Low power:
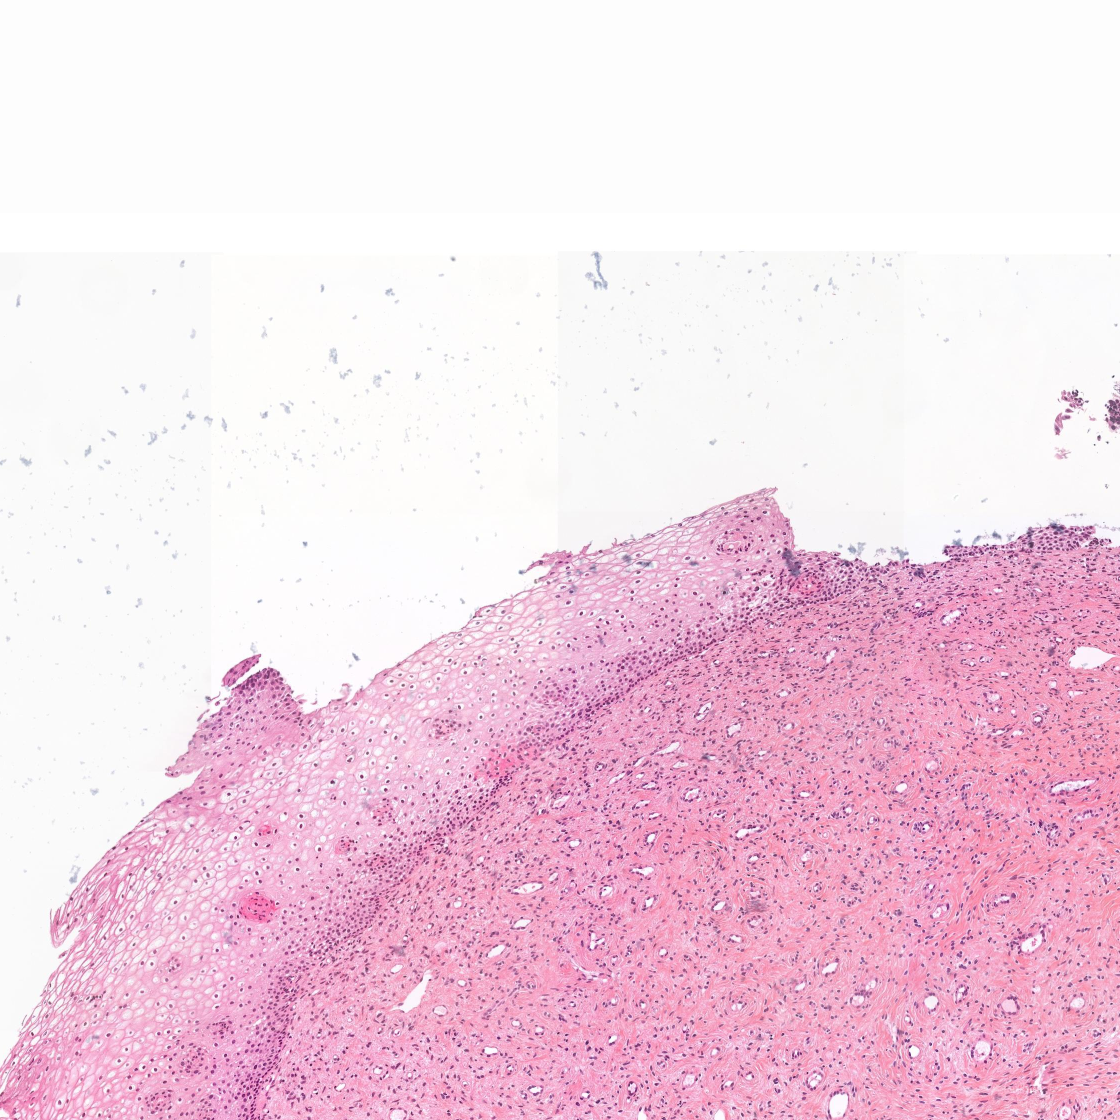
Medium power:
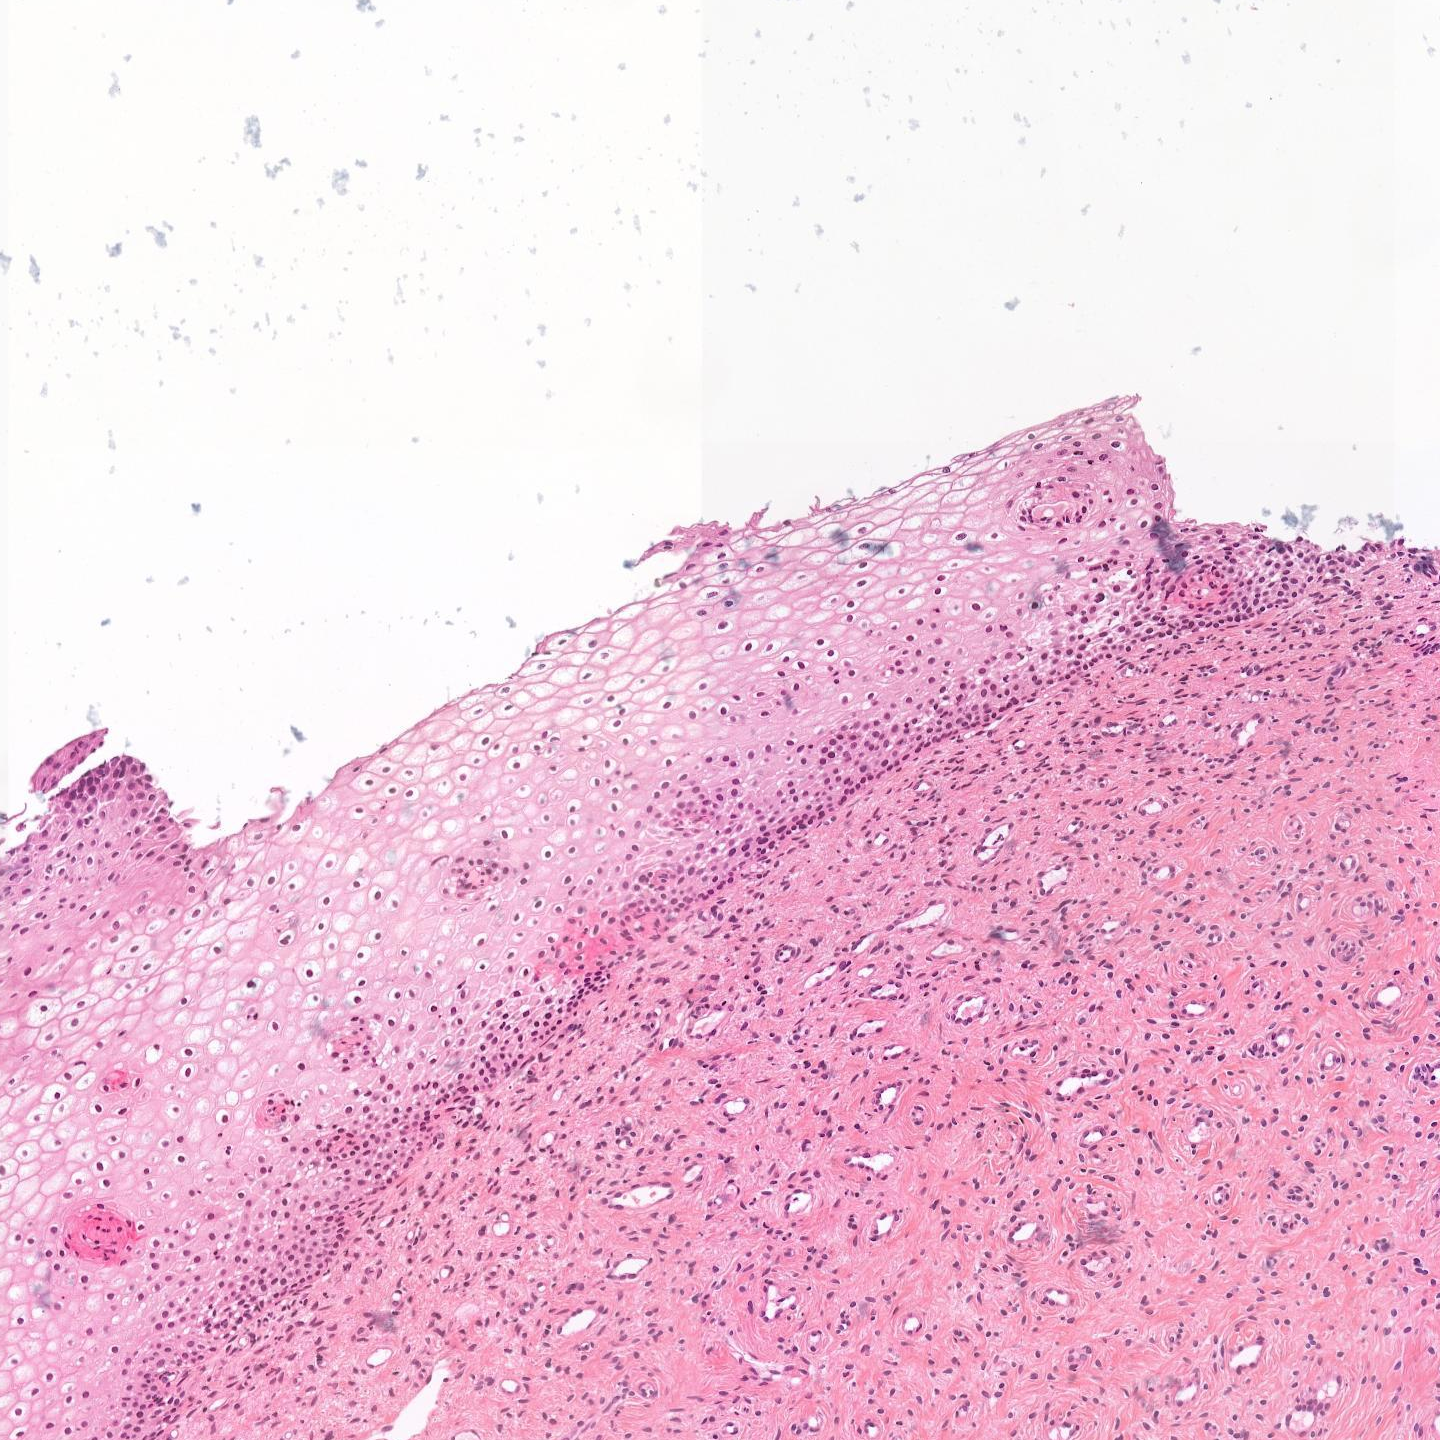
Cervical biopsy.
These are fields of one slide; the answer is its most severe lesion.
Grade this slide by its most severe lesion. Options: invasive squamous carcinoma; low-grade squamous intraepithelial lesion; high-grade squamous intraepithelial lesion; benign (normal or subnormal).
Low-grade squamous intraepithelial lesion.